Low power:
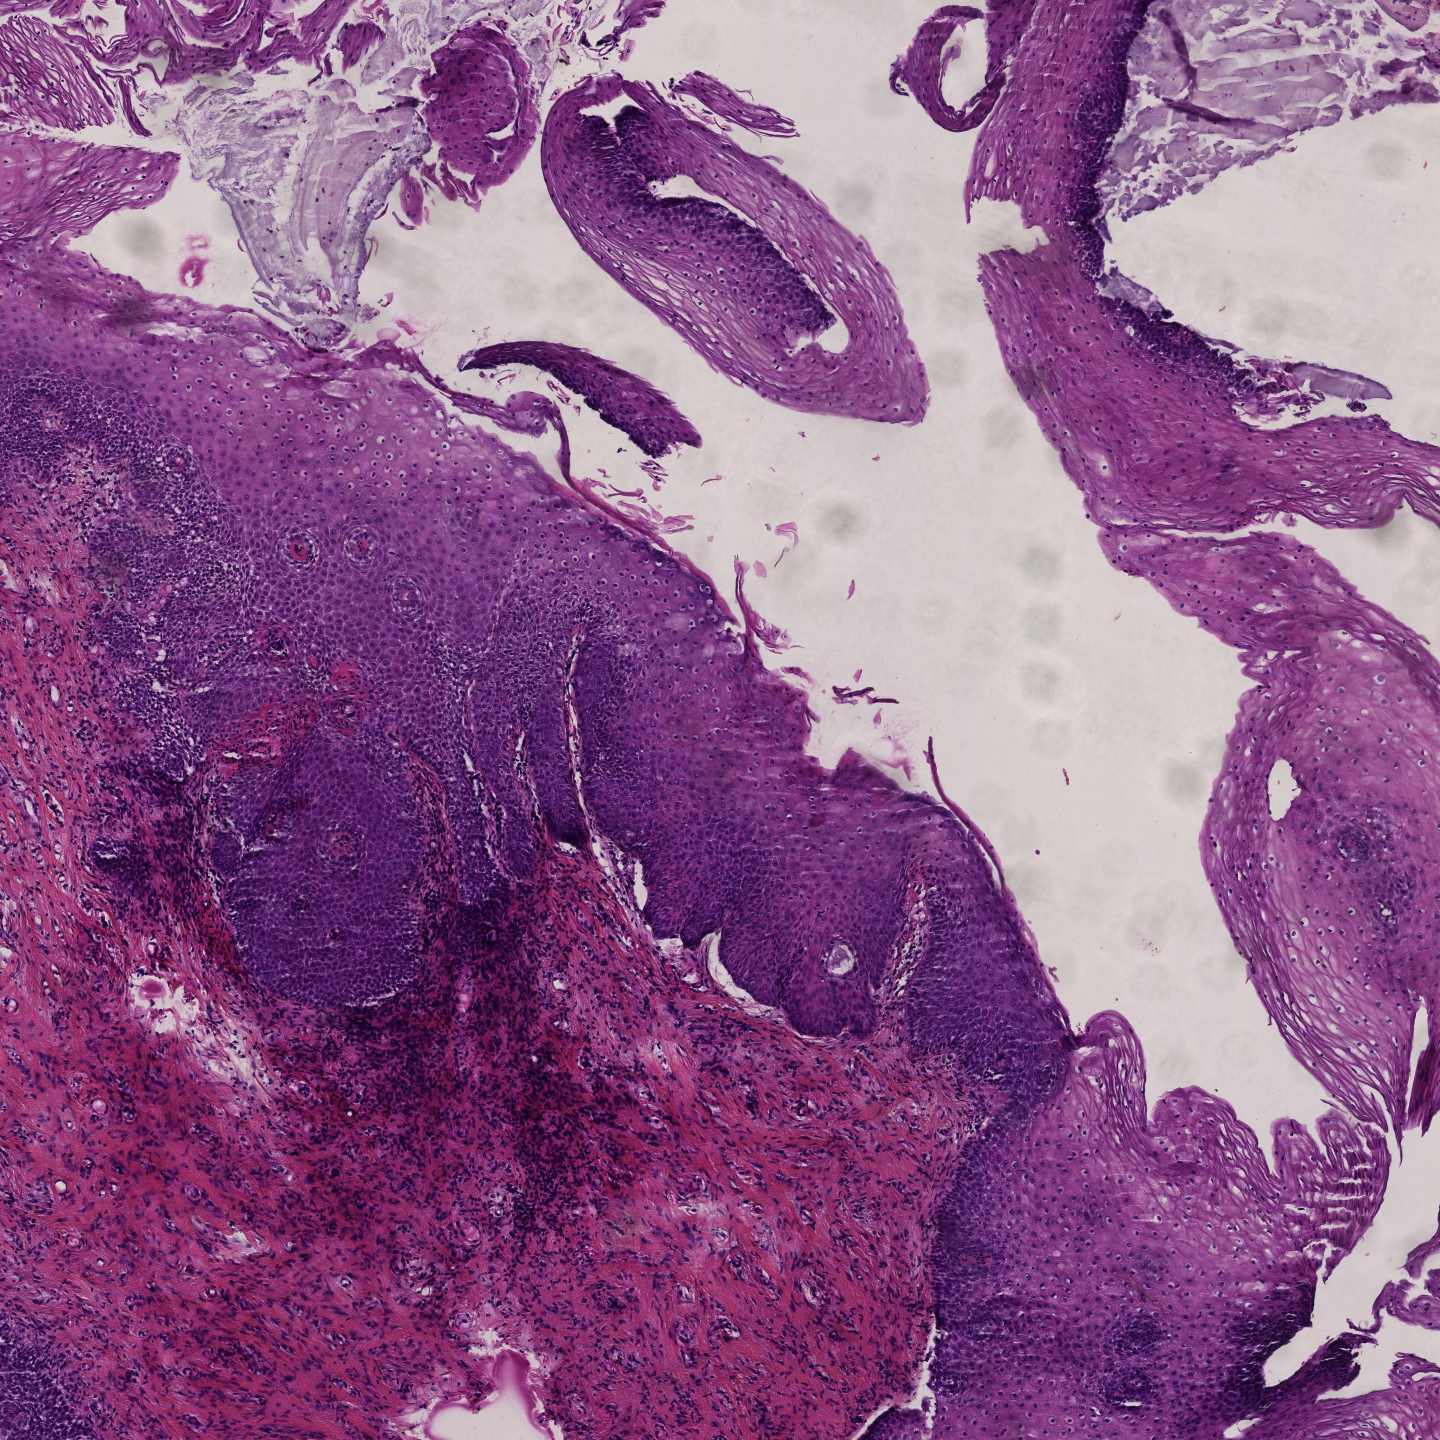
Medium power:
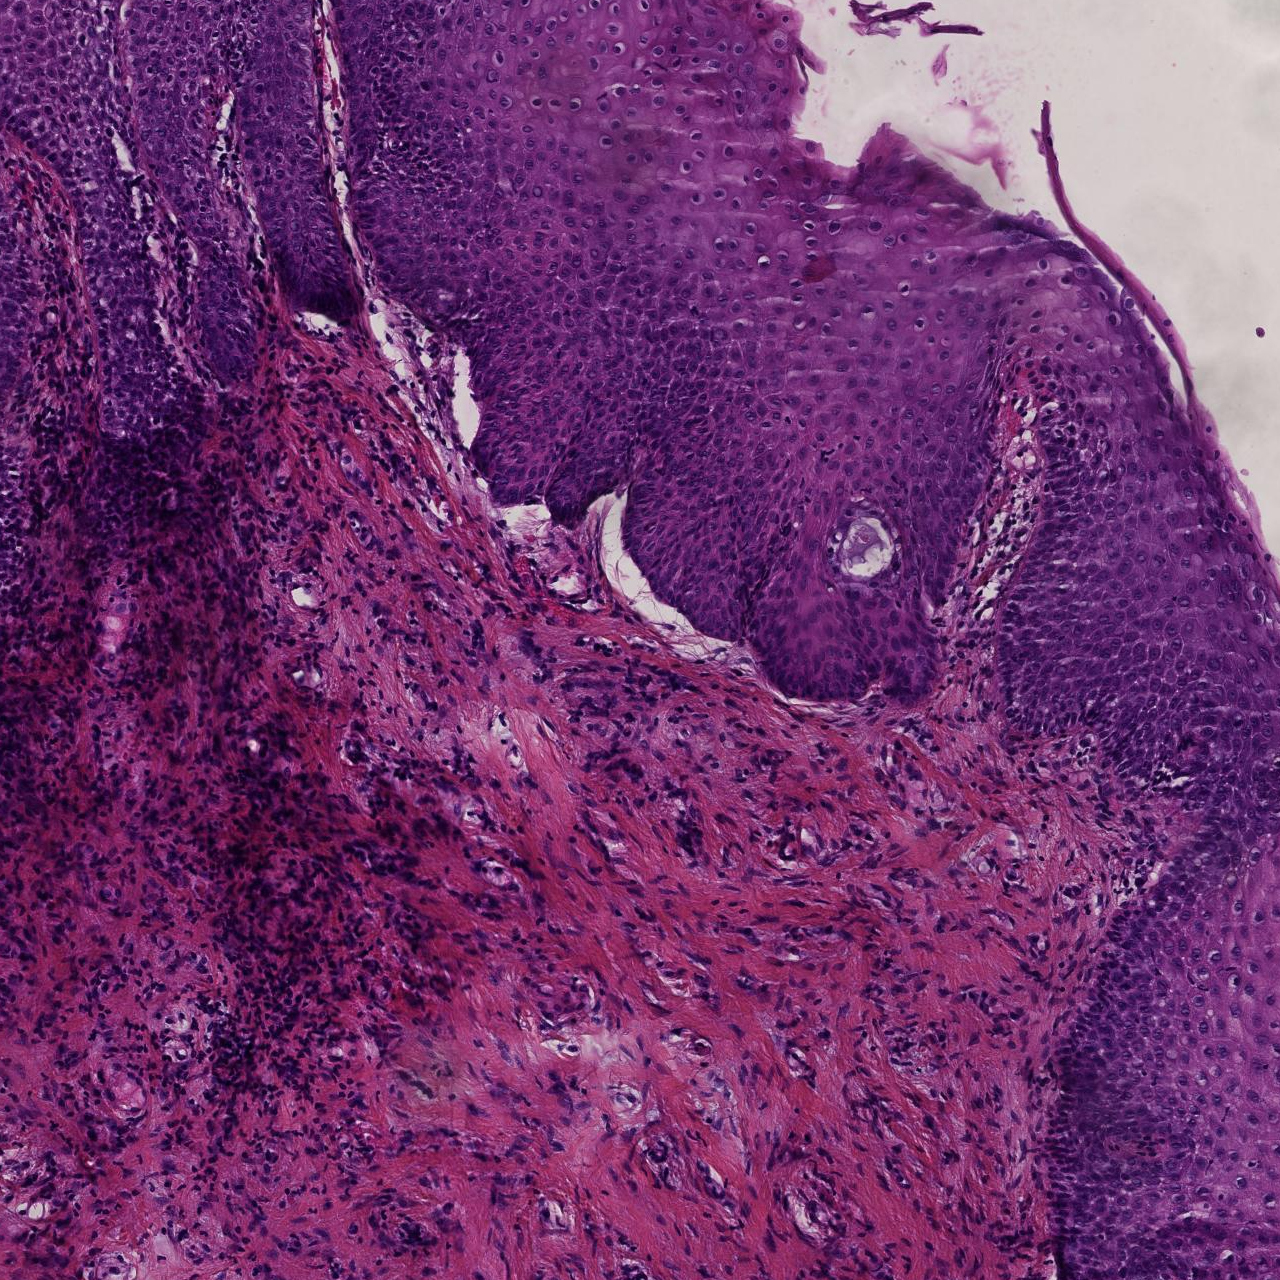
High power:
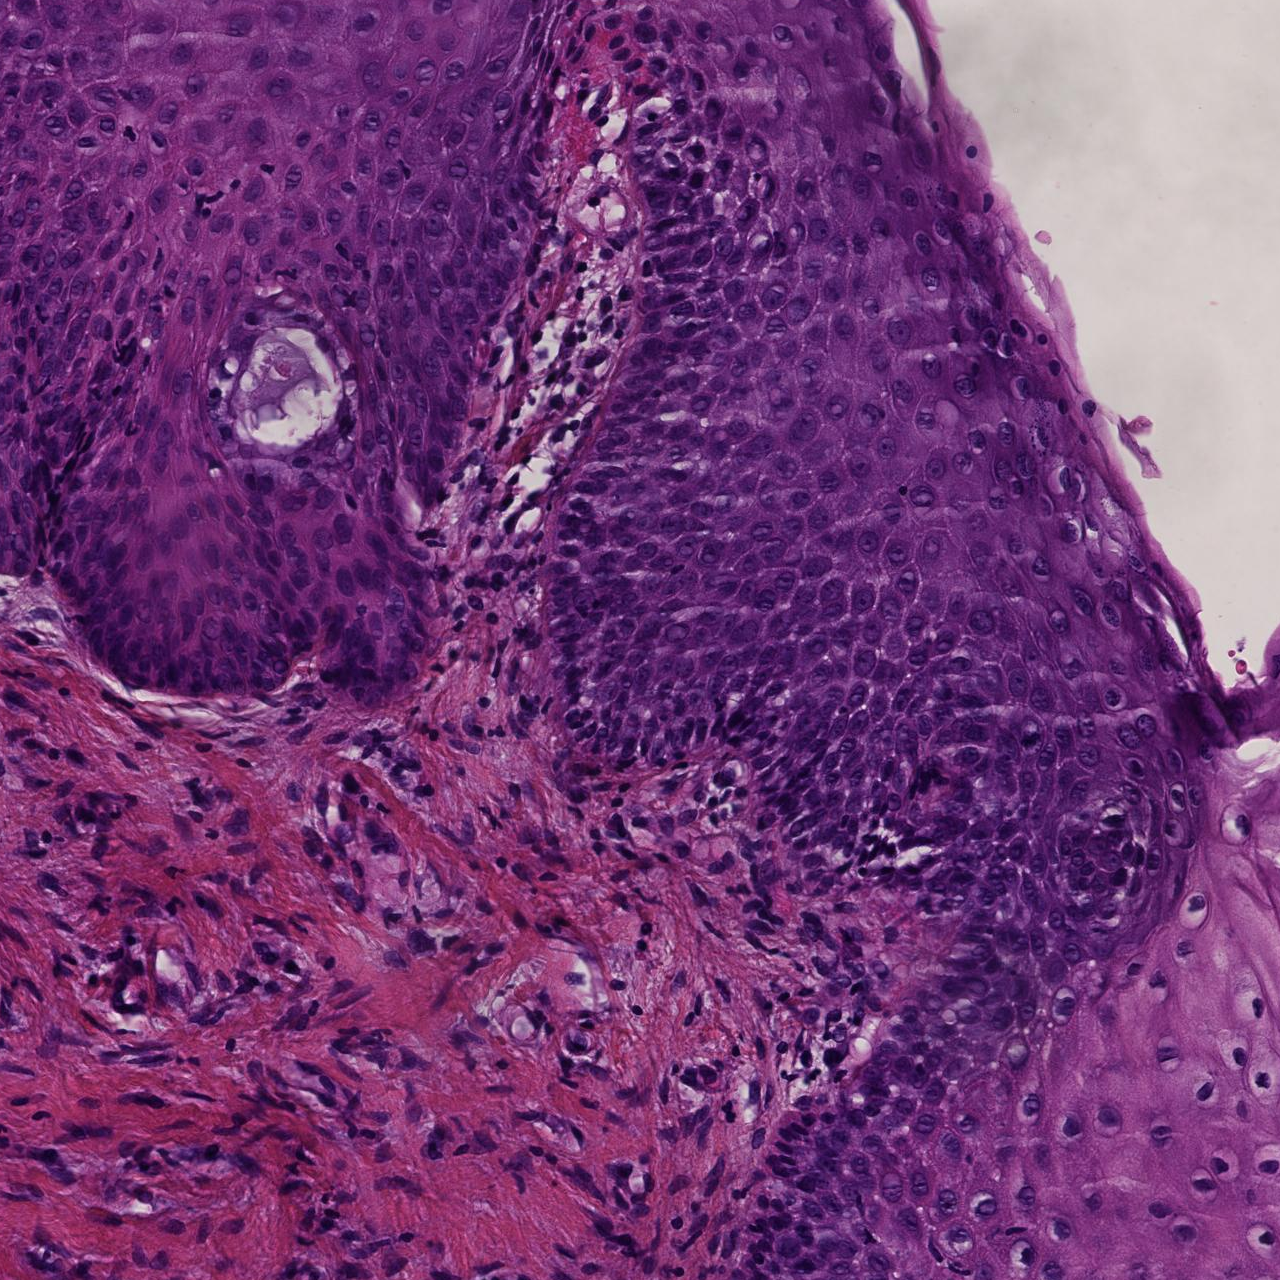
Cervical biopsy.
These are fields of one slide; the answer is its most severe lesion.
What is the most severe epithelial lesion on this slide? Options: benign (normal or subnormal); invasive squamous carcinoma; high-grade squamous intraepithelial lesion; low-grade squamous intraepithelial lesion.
High-grade squamous intraepithelial lesion.